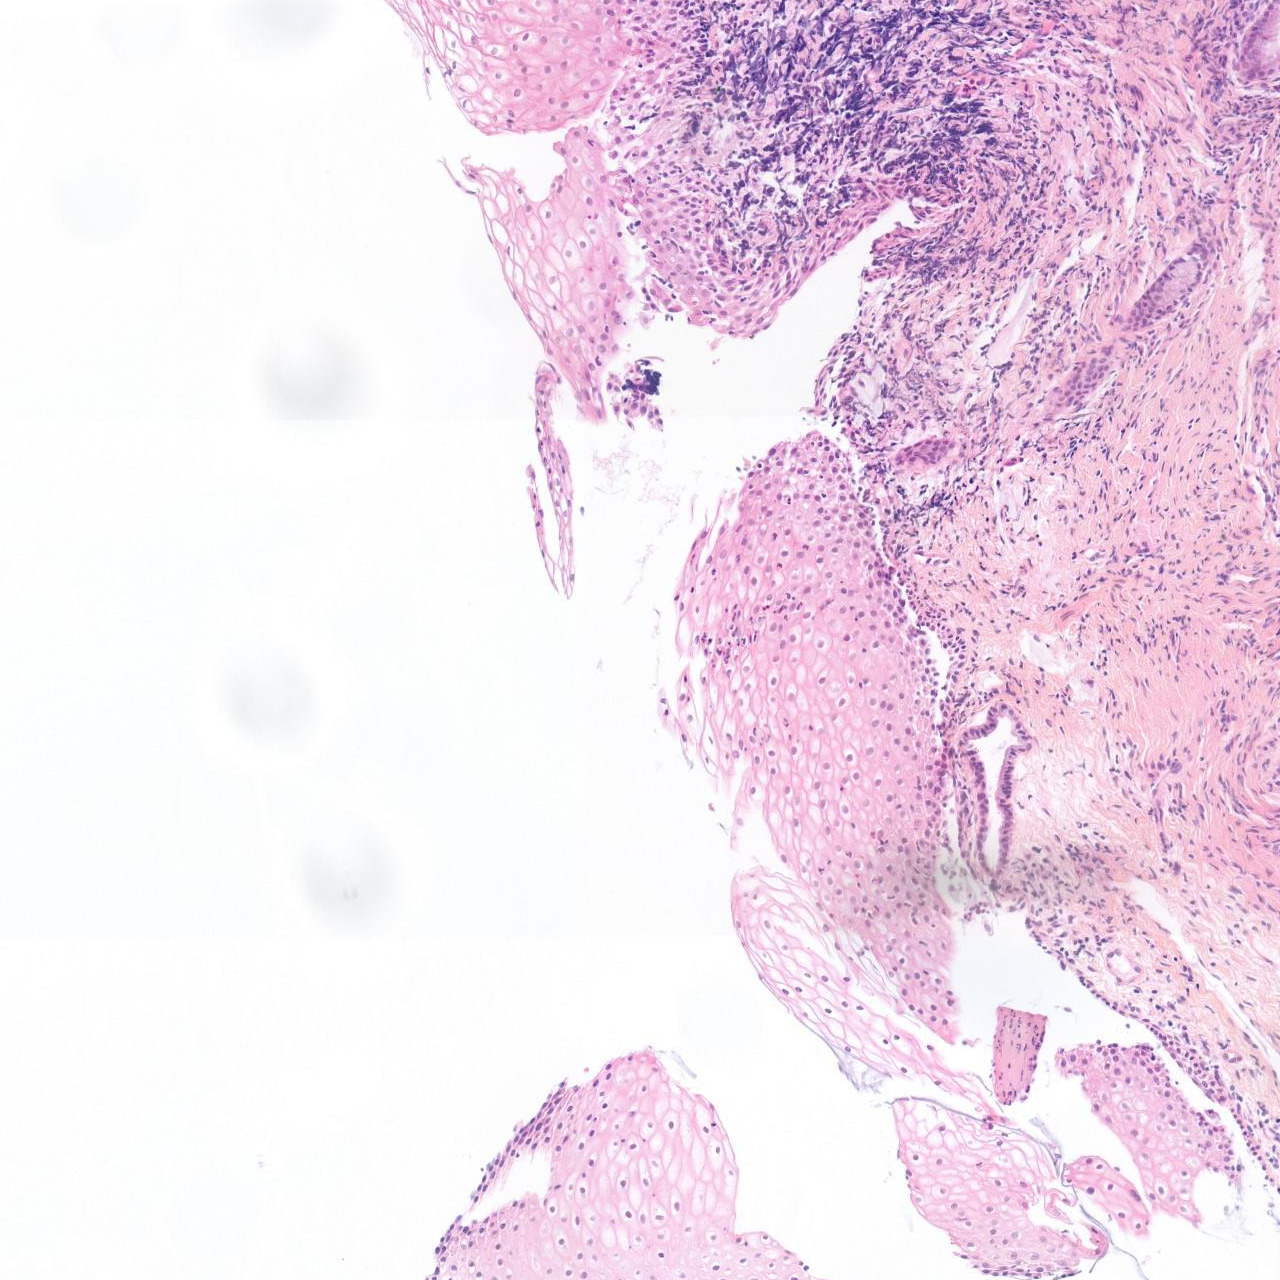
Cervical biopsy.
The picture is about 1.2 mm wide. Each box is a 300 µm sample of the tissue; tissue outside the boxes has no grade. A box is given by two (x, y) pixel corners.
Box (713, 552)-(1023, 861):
Benign (normal or subnormal).